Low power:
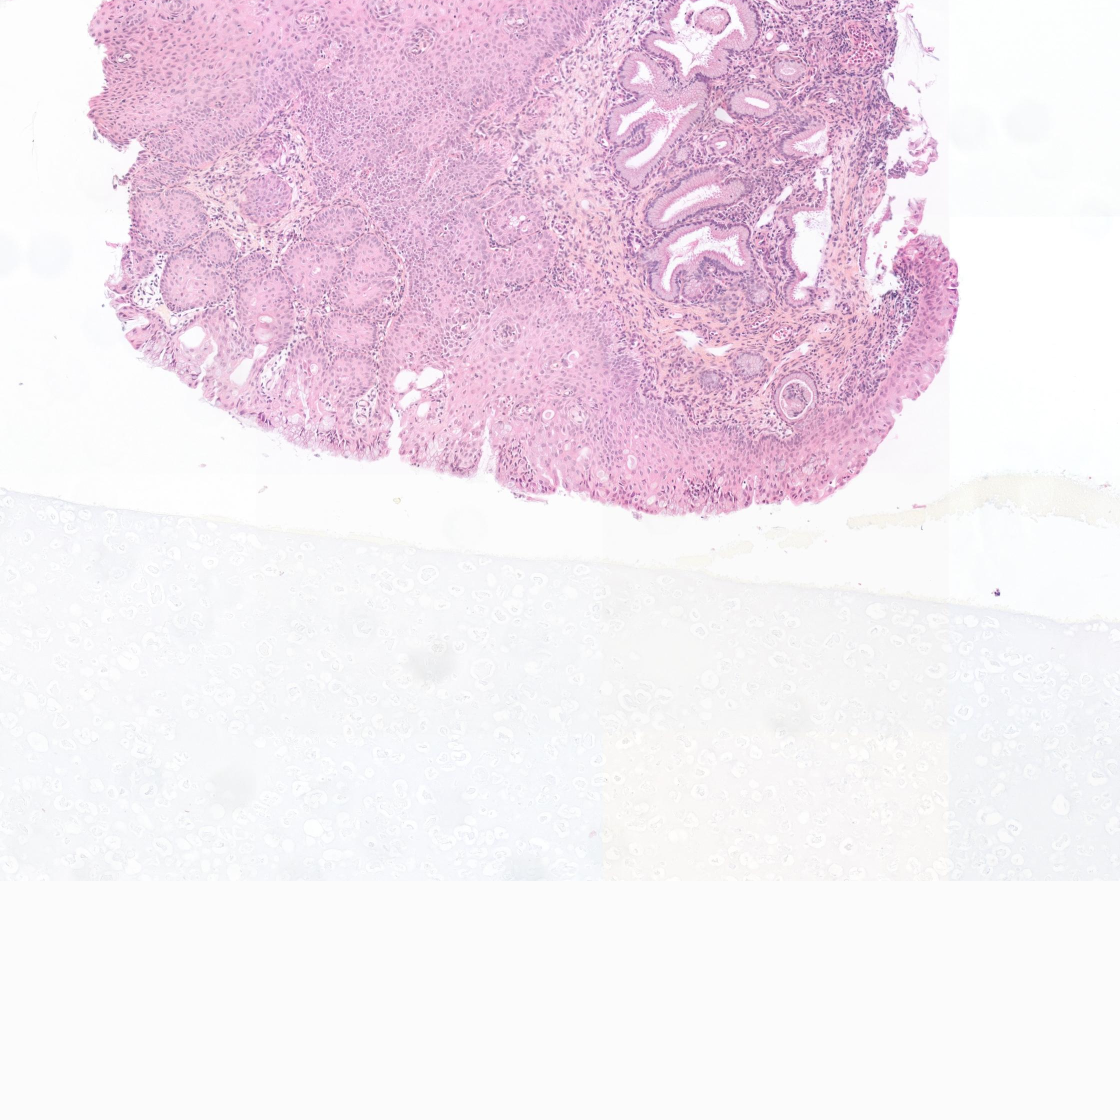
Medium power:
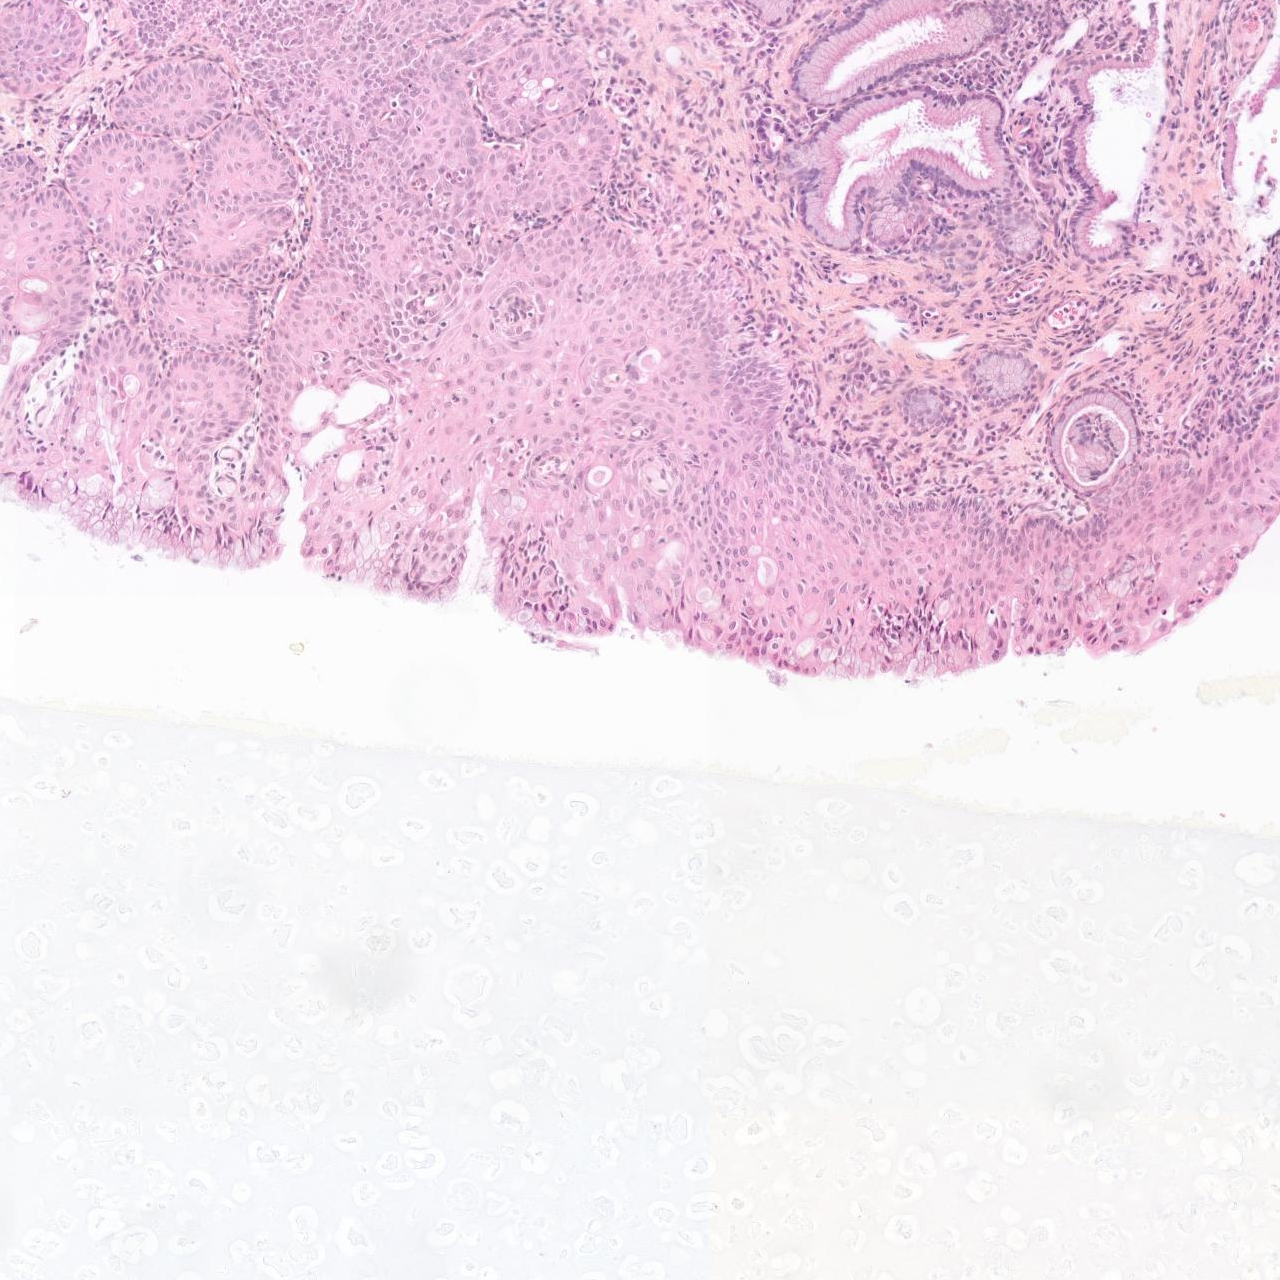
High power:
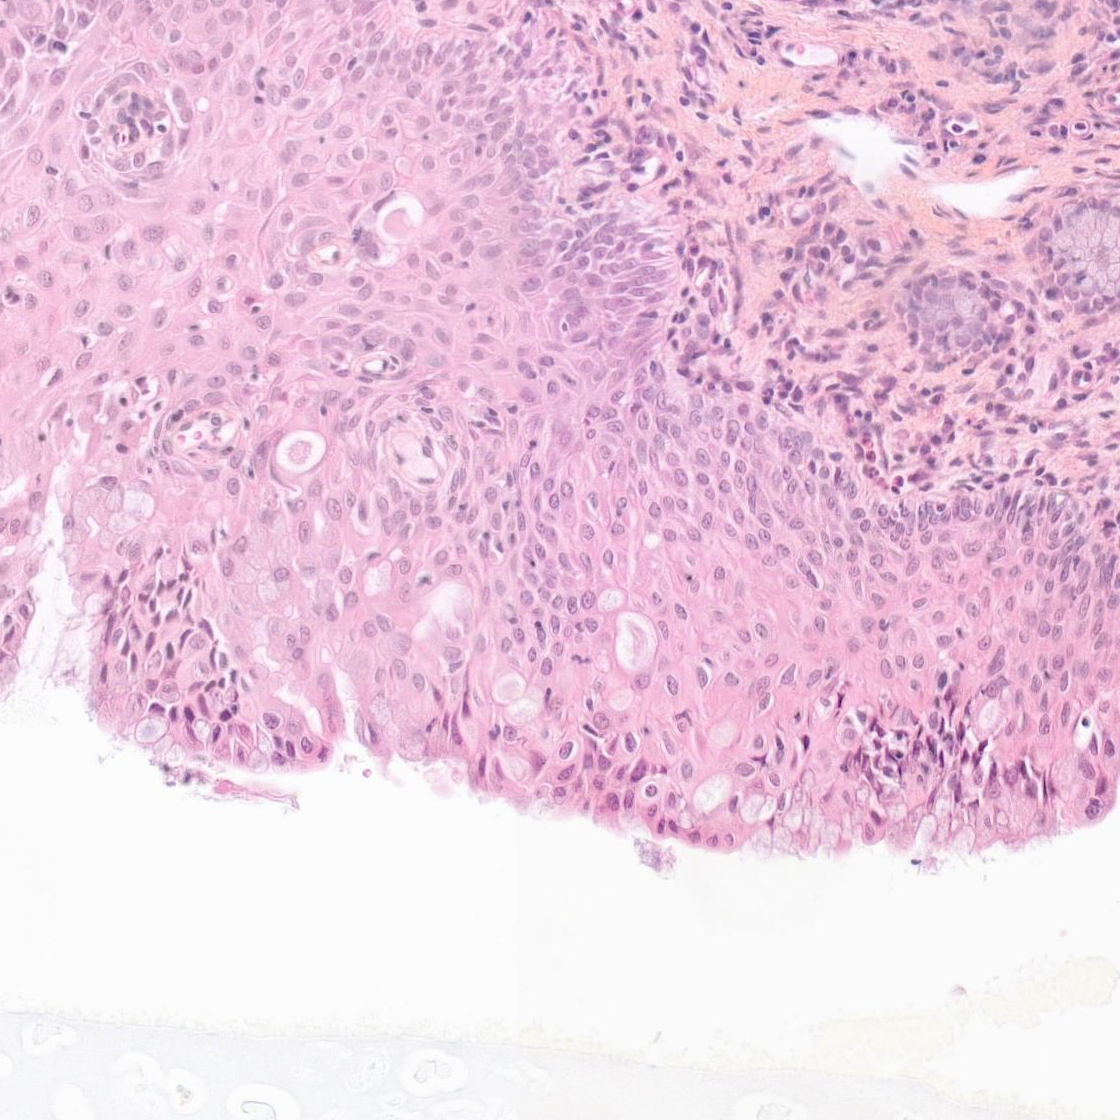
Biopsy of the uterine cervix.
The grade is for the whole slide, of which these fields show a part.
LSIL (low-grade squamous intraepithelial lesion).